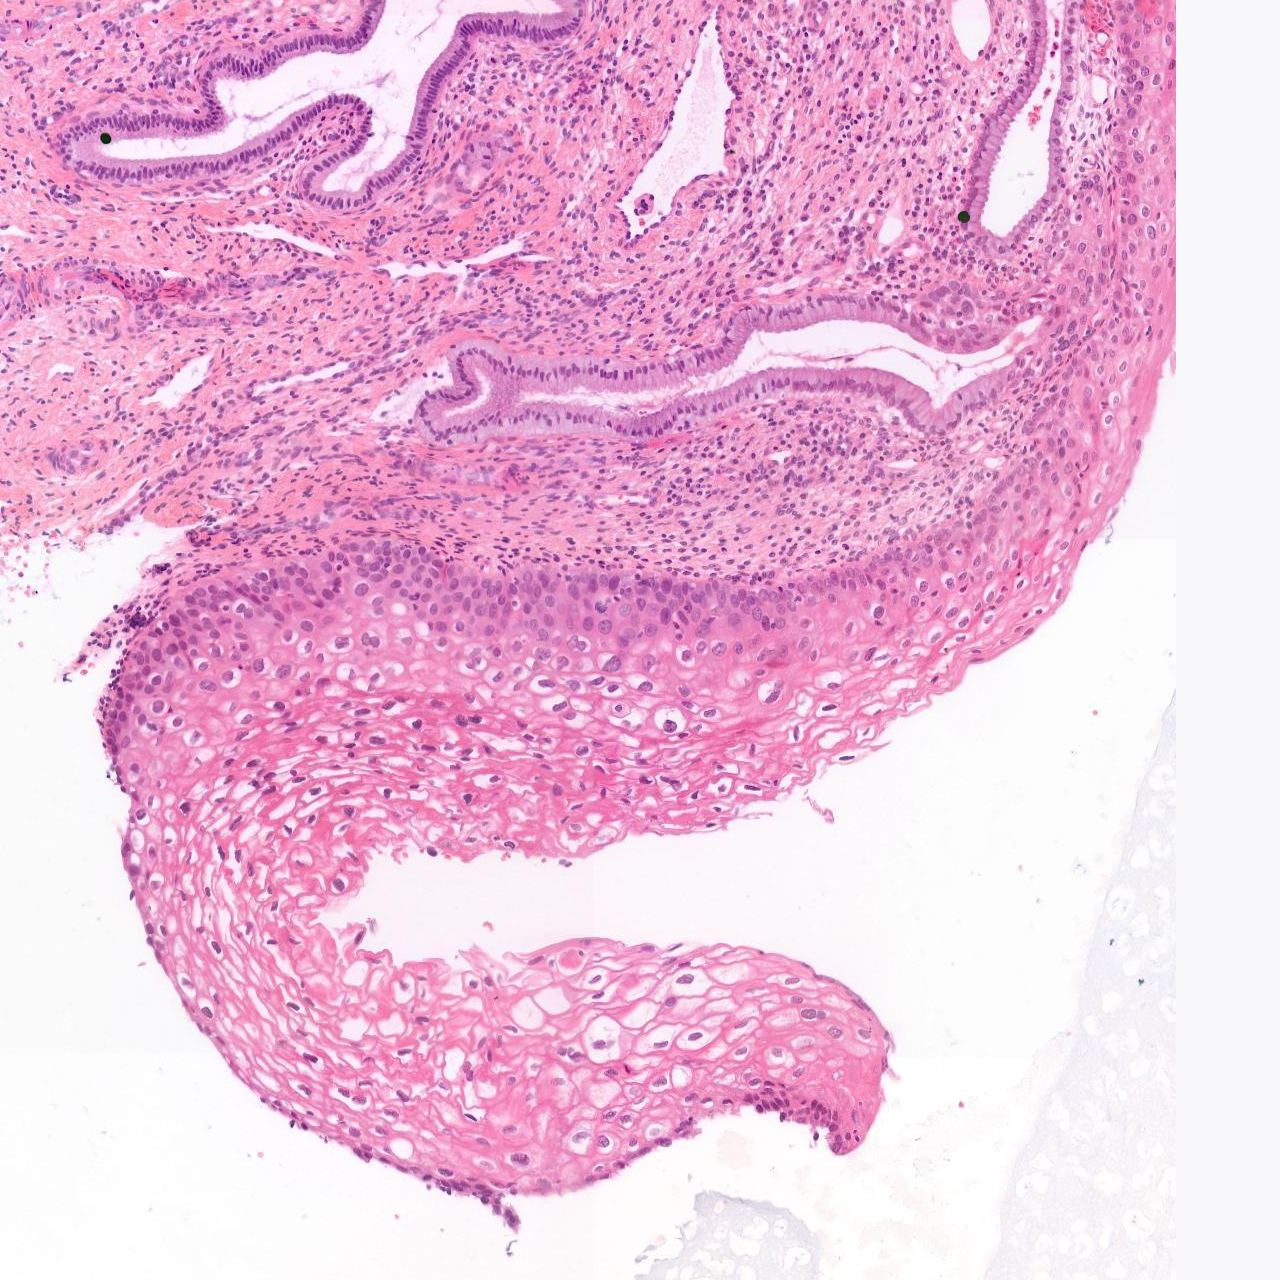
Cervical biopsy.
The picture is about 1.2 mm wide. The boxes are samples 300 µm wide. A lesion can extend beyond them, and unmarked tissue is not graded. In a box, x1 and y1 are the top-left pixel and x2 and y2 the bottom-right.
Low-grade squamous intraepithelial lesion: x1=811 y1=425 x2=1121 y2=734; x1=100 y1=567 x2=409 y2=876; x1=465 y1=515 x2=774 y2=824; x1=426 y1=908 x2=735 y2=1218